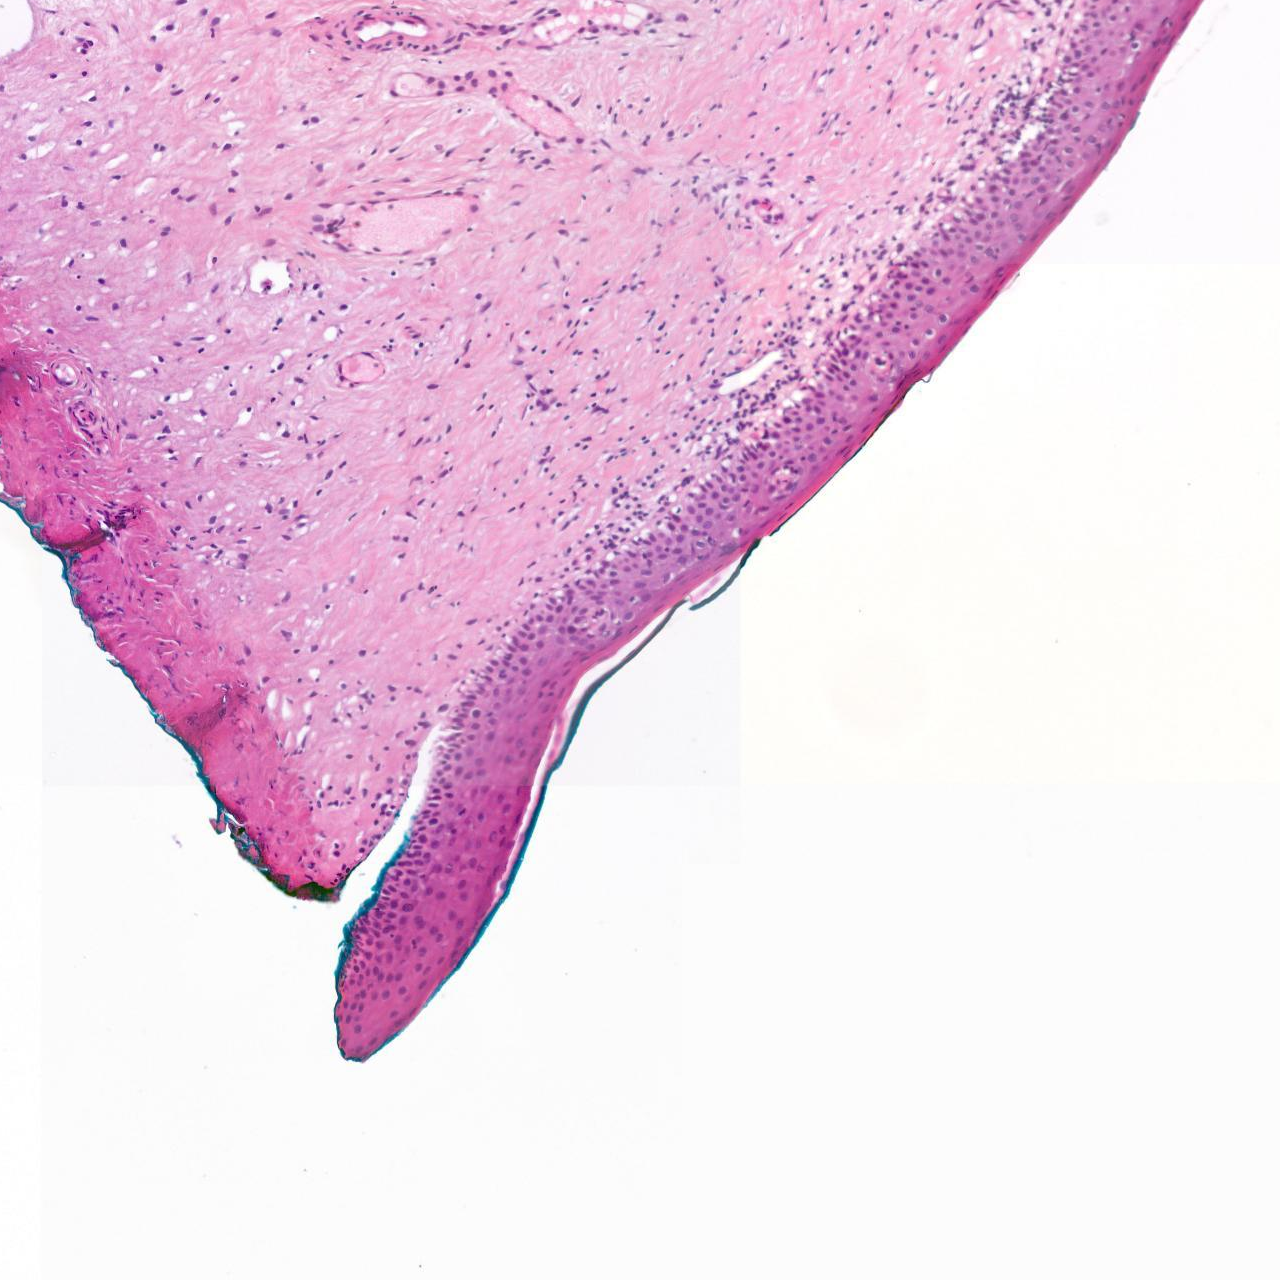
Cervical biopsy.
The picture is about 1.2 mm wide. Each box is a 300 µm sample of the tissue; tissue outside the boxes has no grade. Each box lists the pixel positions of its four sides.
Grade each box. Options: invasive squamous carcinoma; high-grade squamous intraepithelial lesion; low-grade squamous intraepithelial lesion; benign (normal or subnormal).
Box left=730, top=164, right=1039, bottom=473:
Benign (normal or subnormal).
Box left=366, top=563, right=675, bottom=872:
Benign (normal or subnormal).